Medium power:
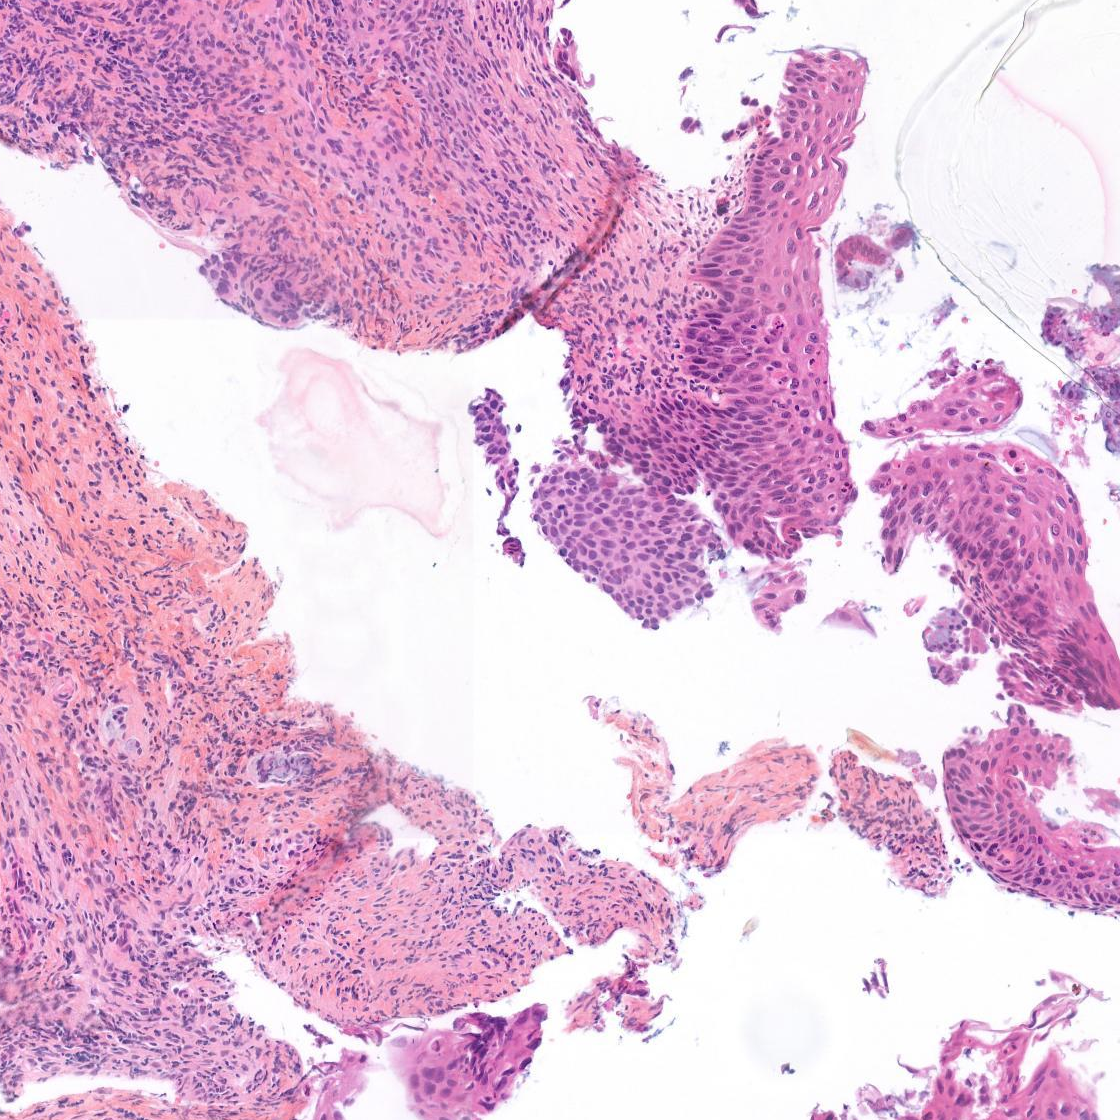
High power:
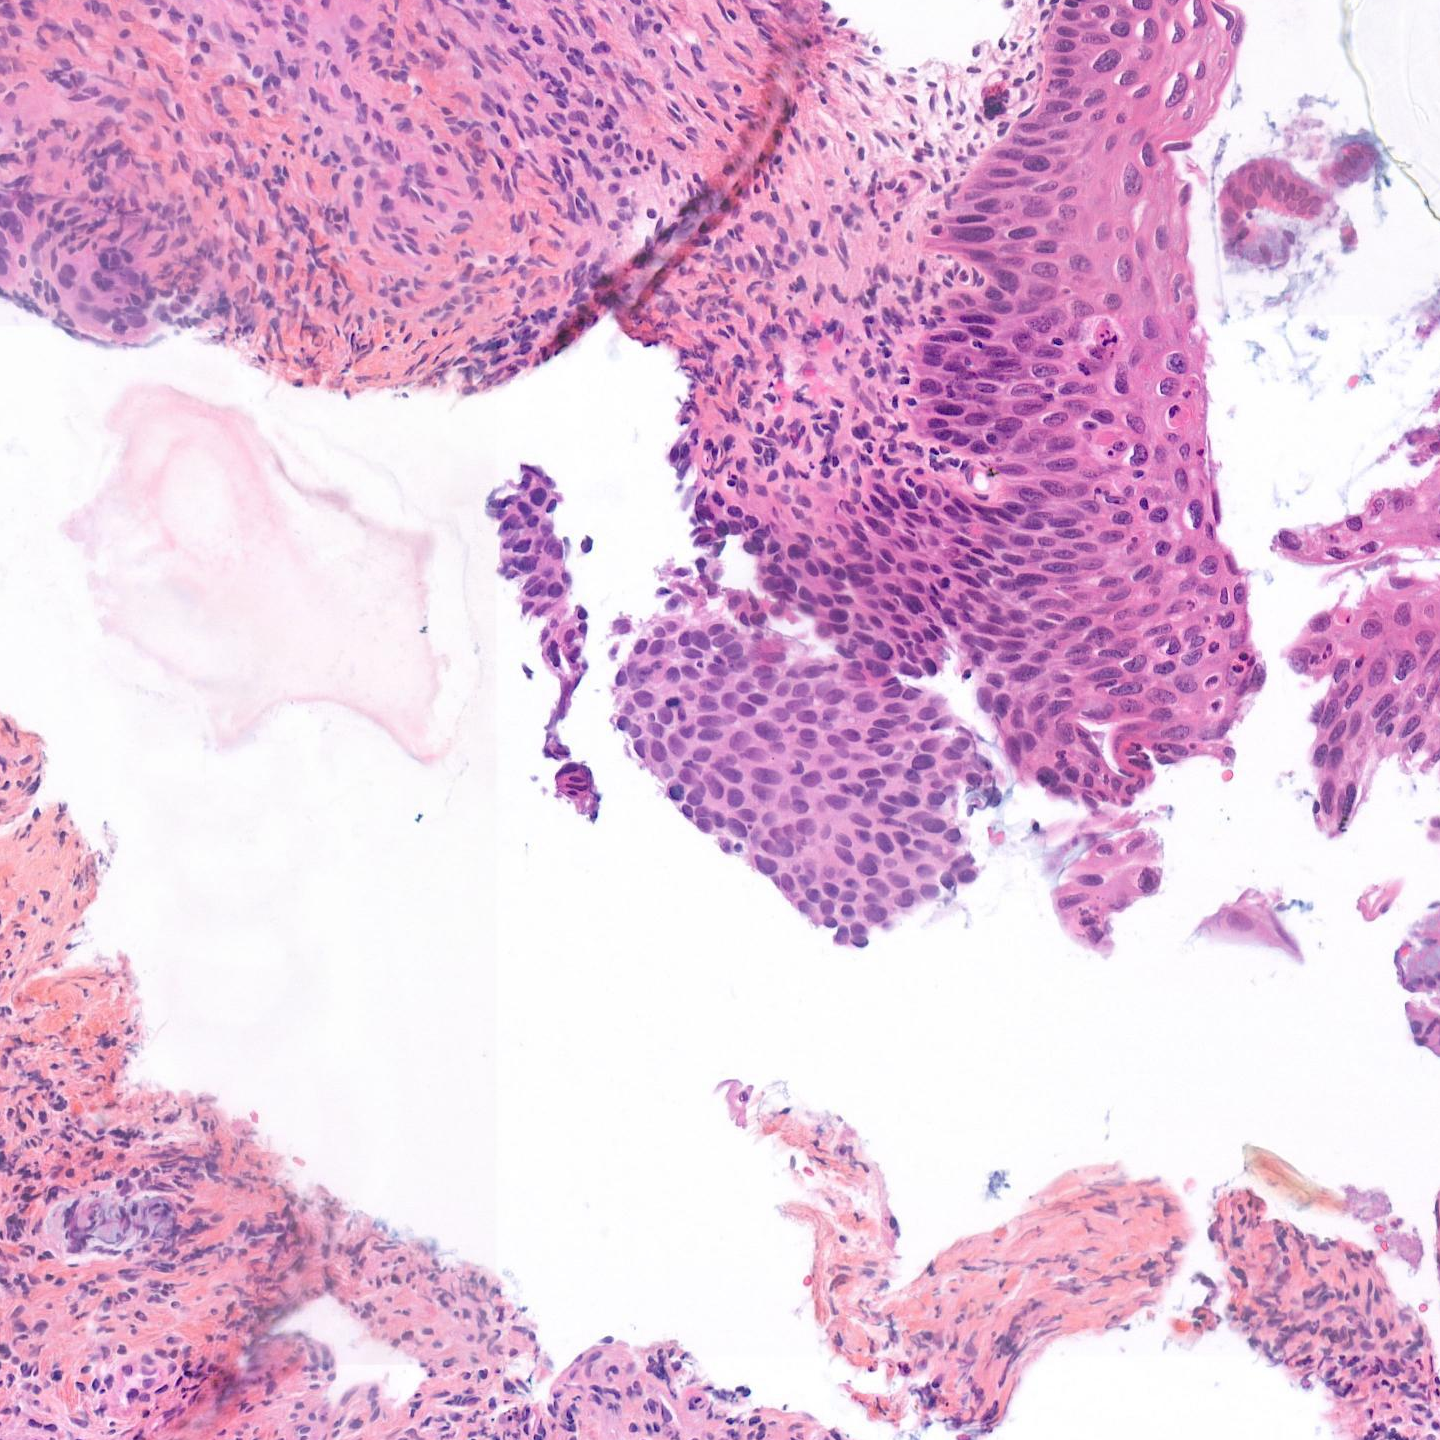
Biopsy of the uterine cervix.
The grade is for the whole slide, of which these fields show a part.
Slide grade: high-grade squamous intraepithelial lesion.